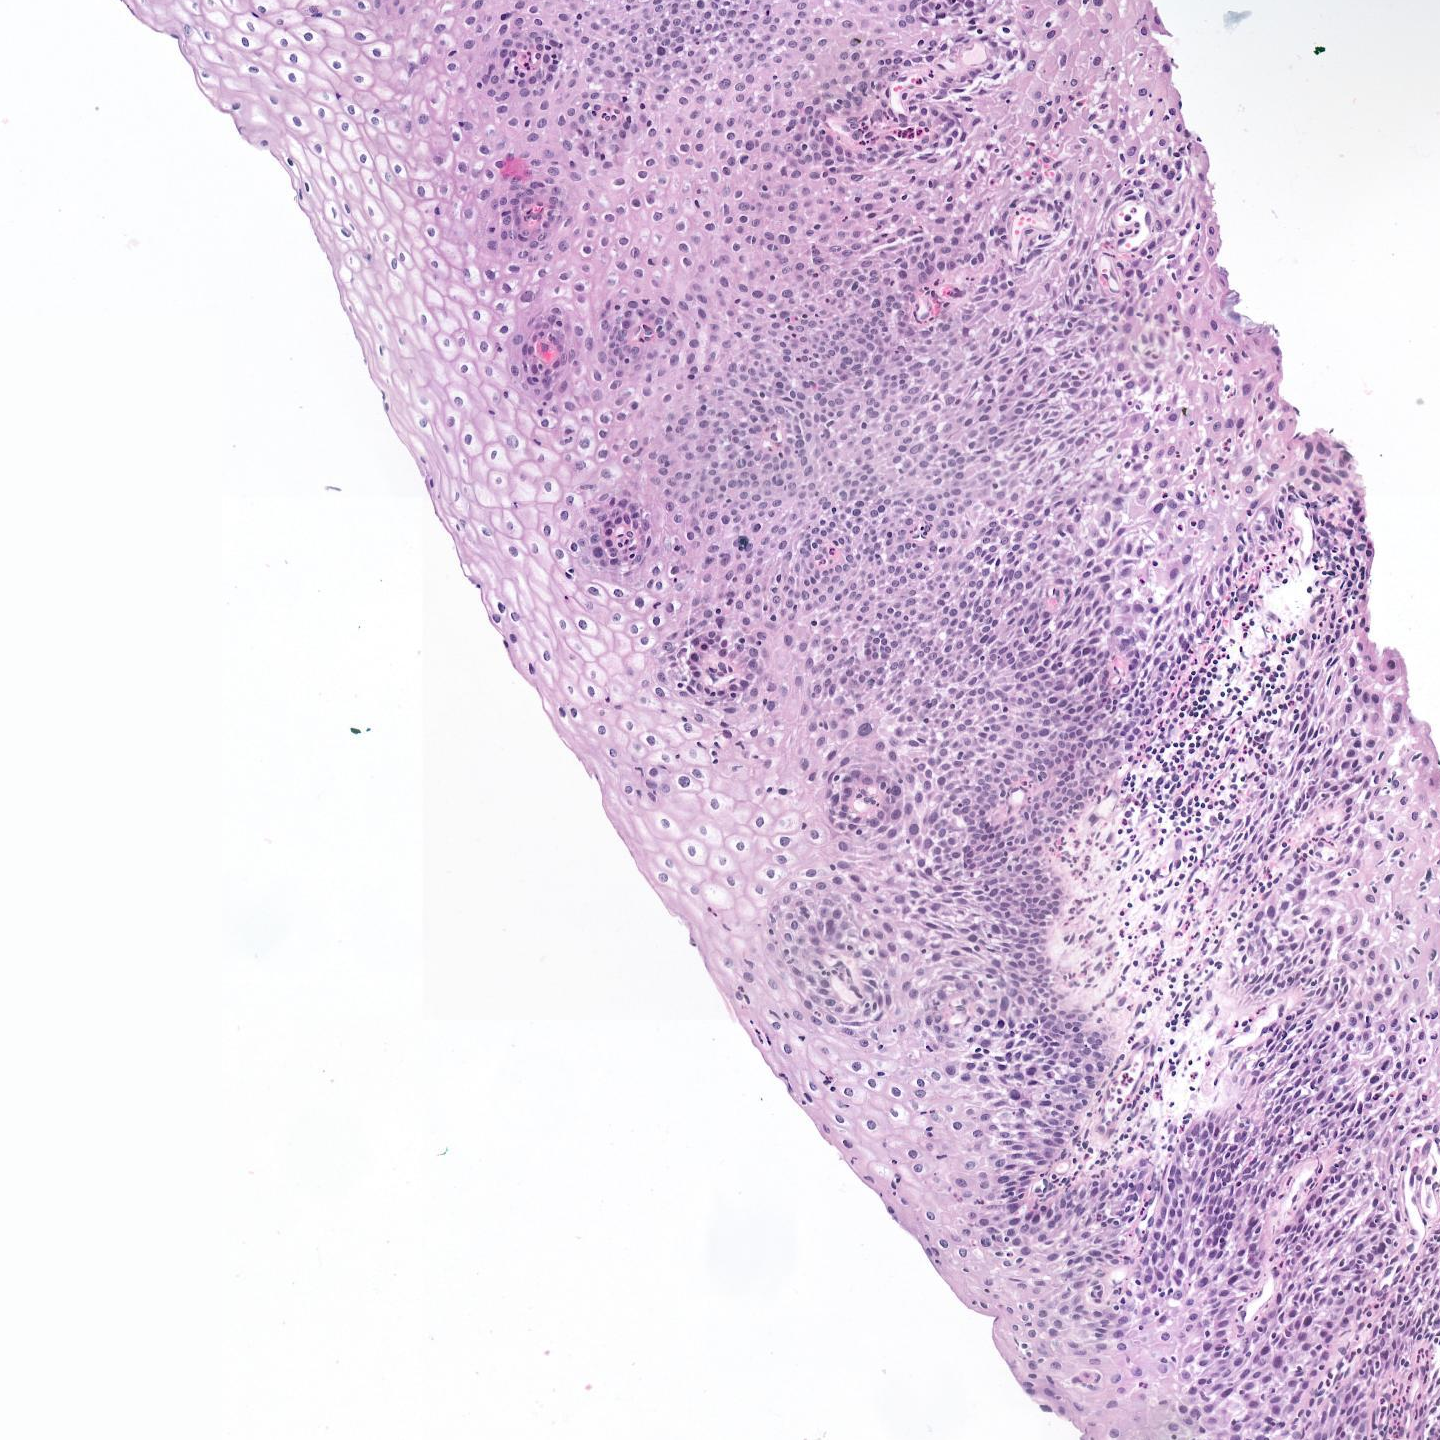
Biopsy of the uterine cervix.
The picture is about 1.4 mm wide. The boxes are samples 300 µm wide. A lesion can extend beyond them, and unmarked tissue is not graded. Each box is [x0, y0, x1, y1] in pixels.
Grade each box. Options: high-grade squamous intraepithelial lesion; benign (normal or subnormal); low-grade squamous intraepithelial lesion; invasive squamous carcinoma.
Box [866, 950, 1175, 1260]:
Benign (normal or subnormal).